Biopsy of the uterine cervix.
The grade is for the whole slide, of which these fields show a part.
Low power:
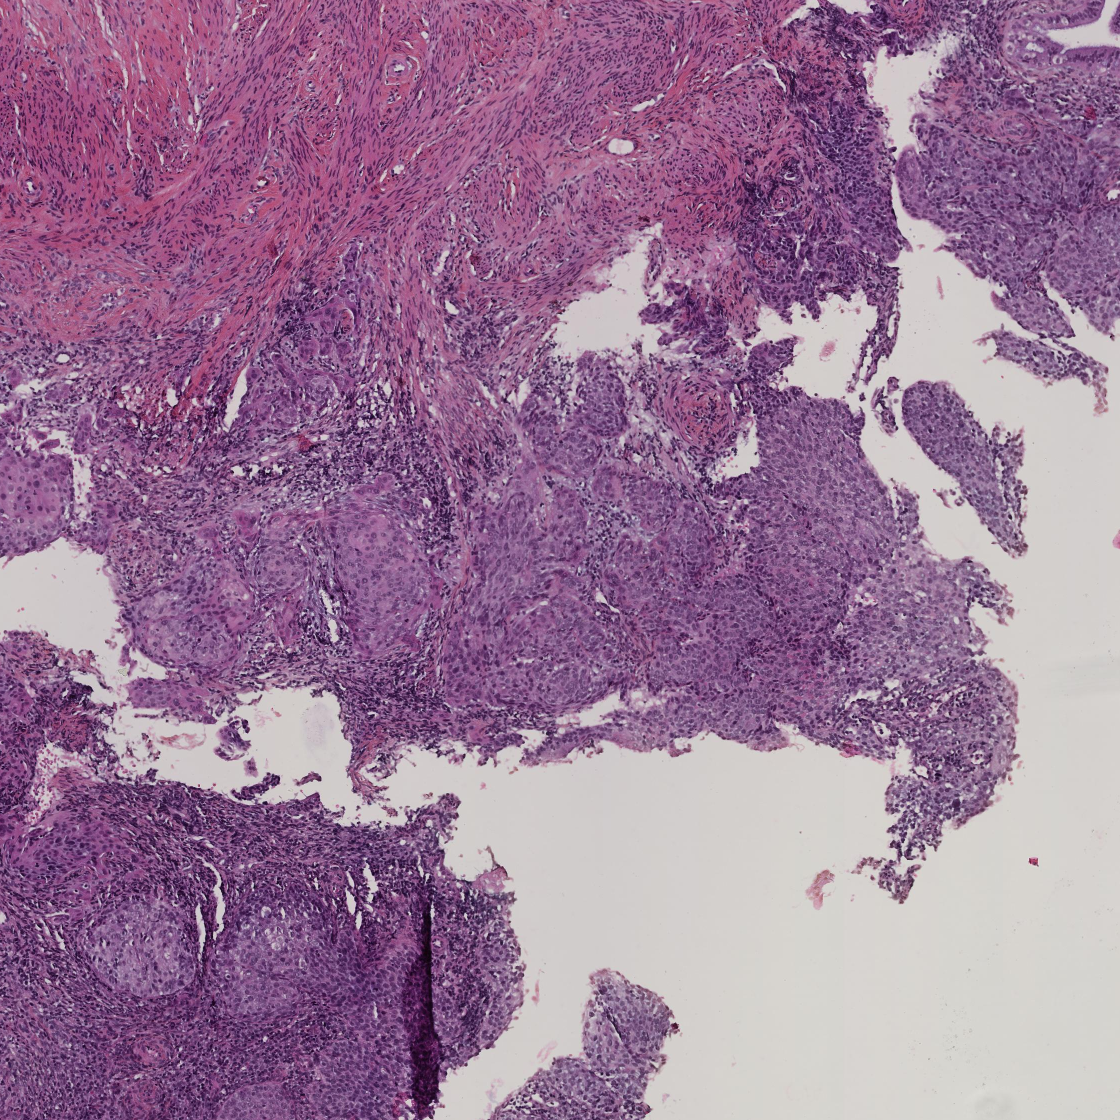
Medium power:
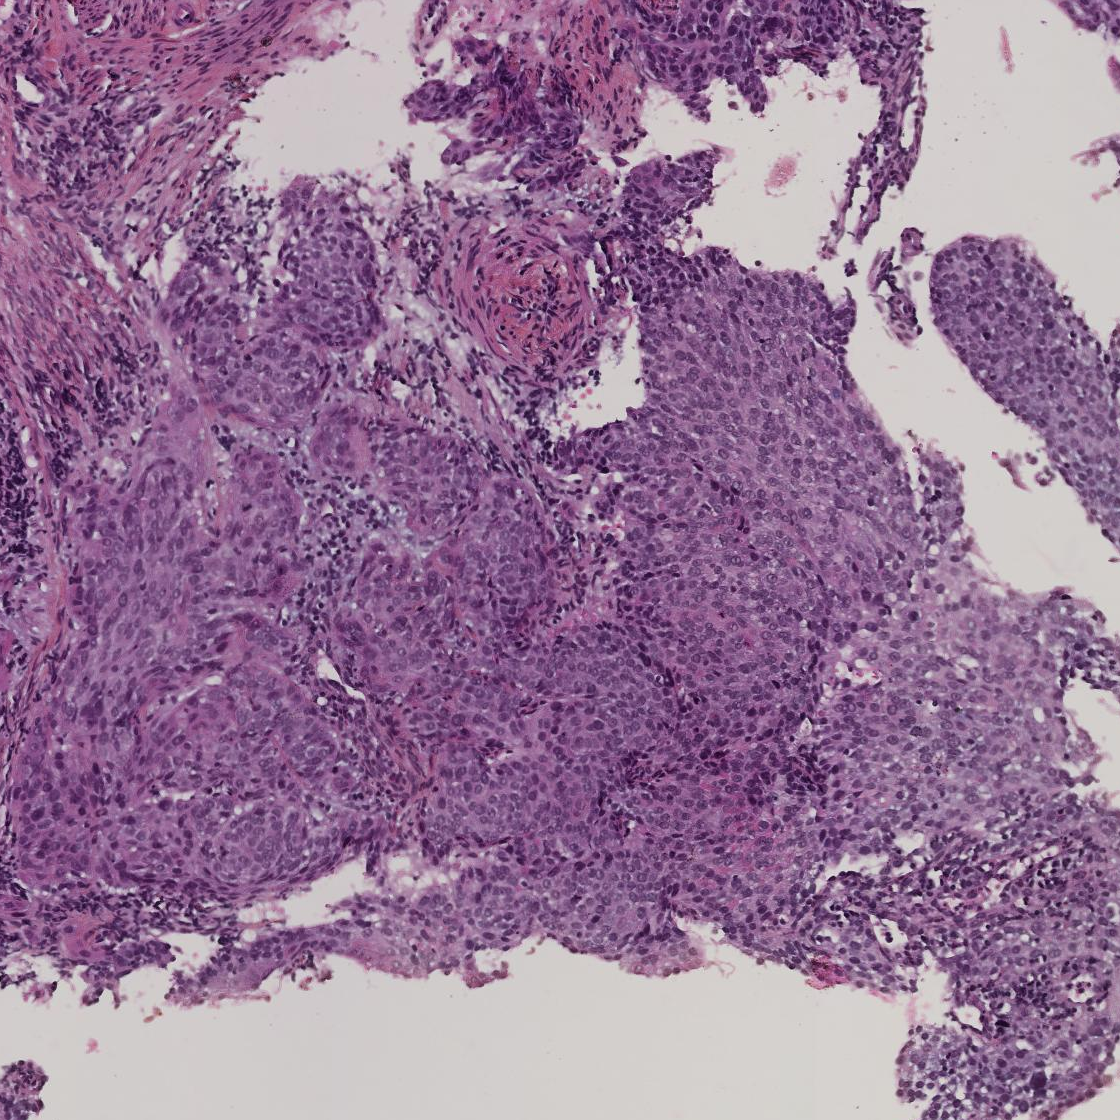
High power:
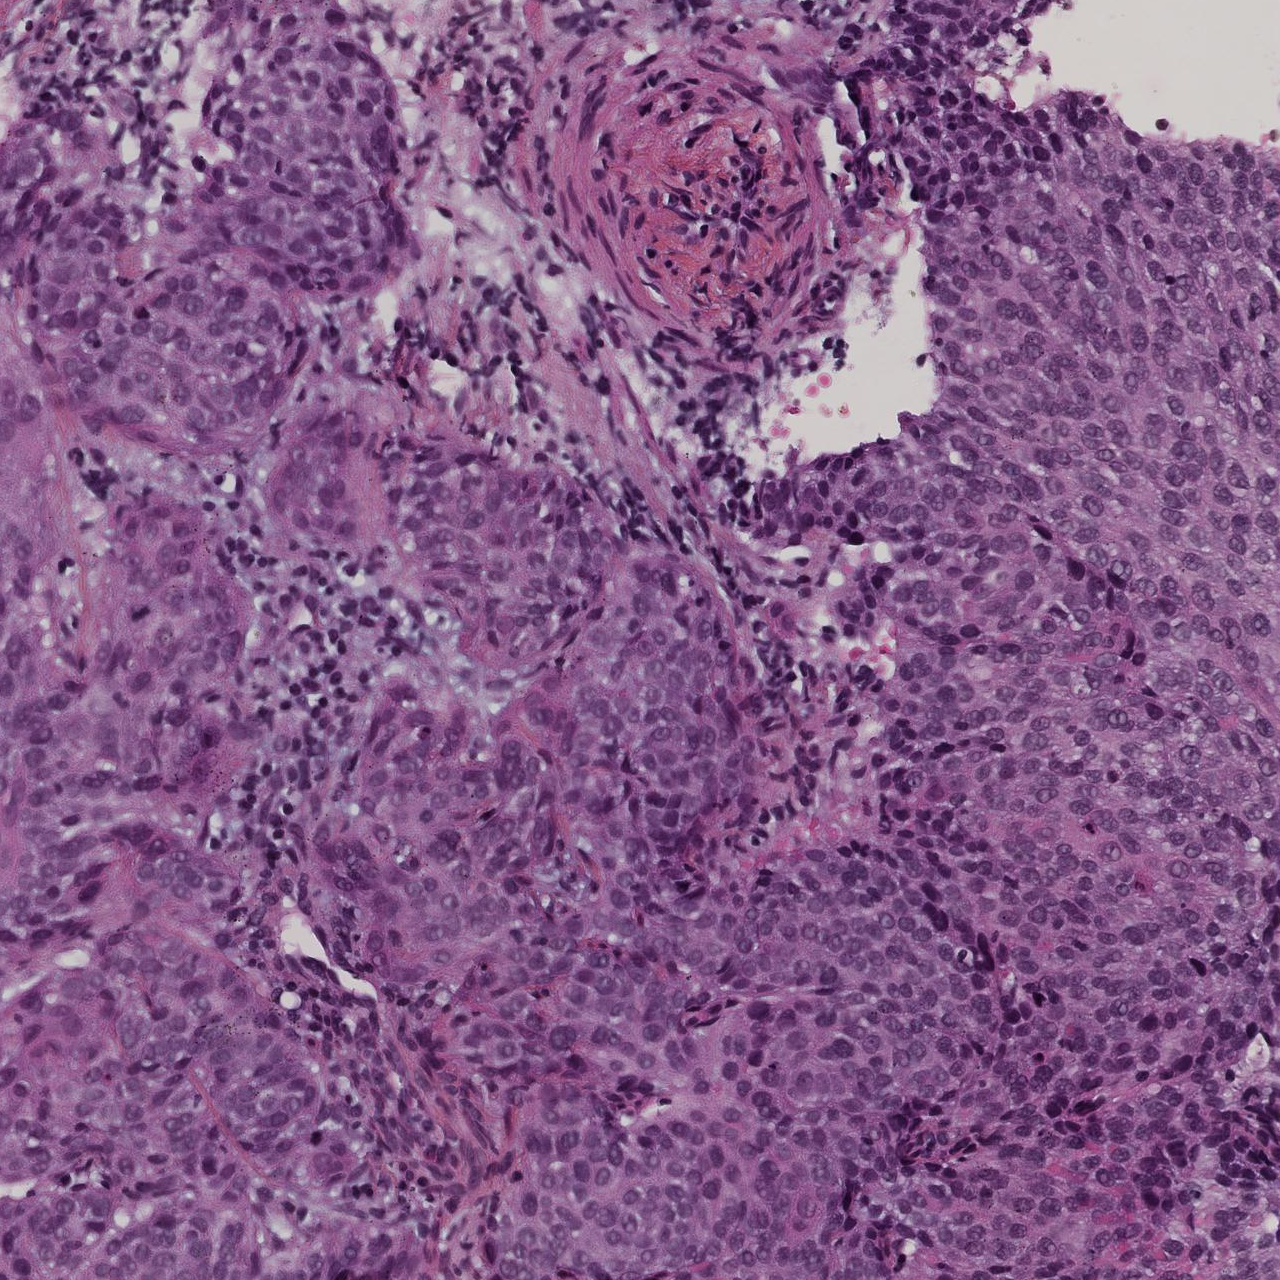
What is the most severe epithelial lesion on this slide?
Most severe finding on the slide: invasive squamous carcinoma.